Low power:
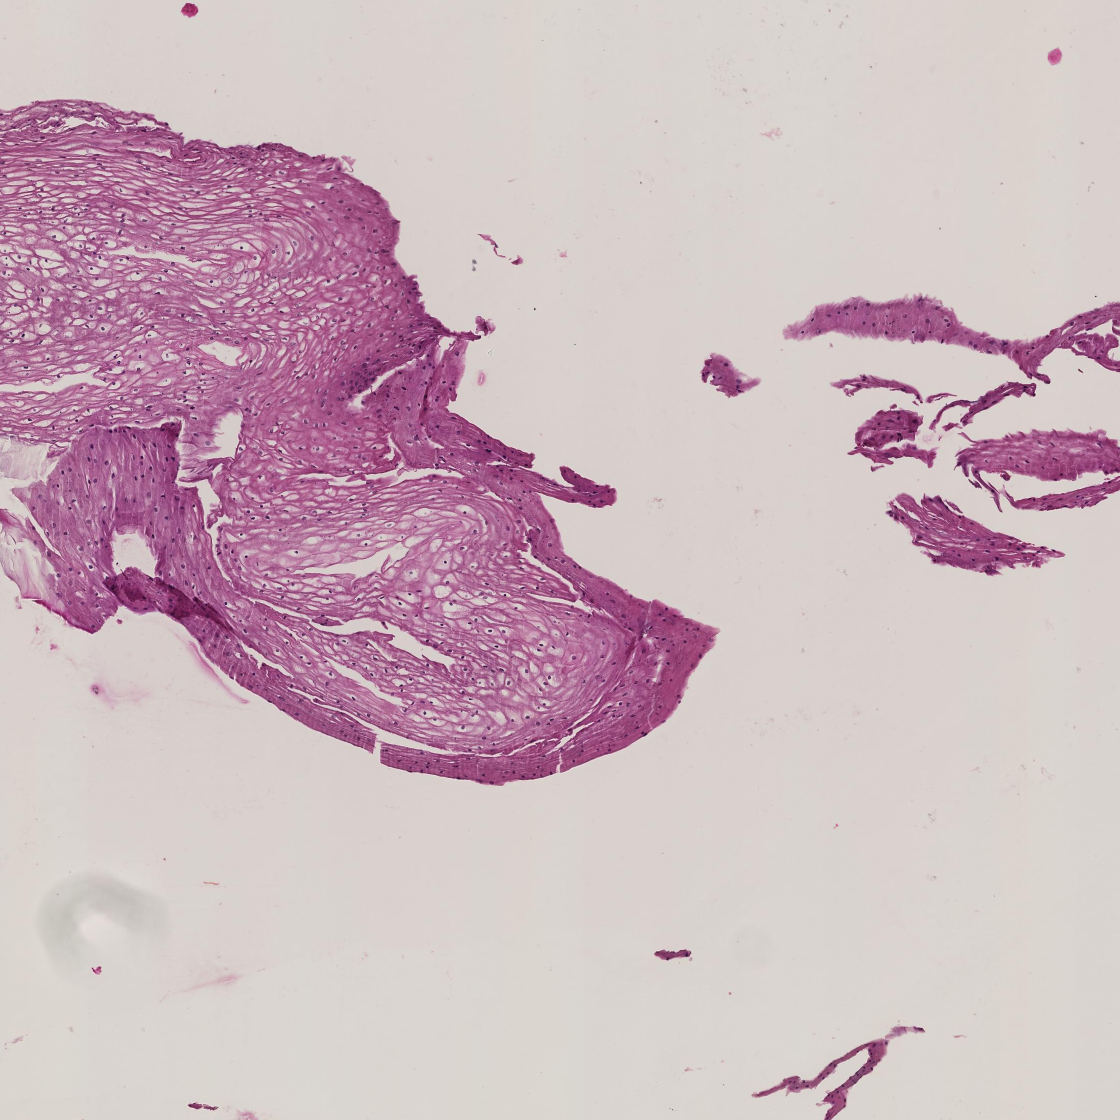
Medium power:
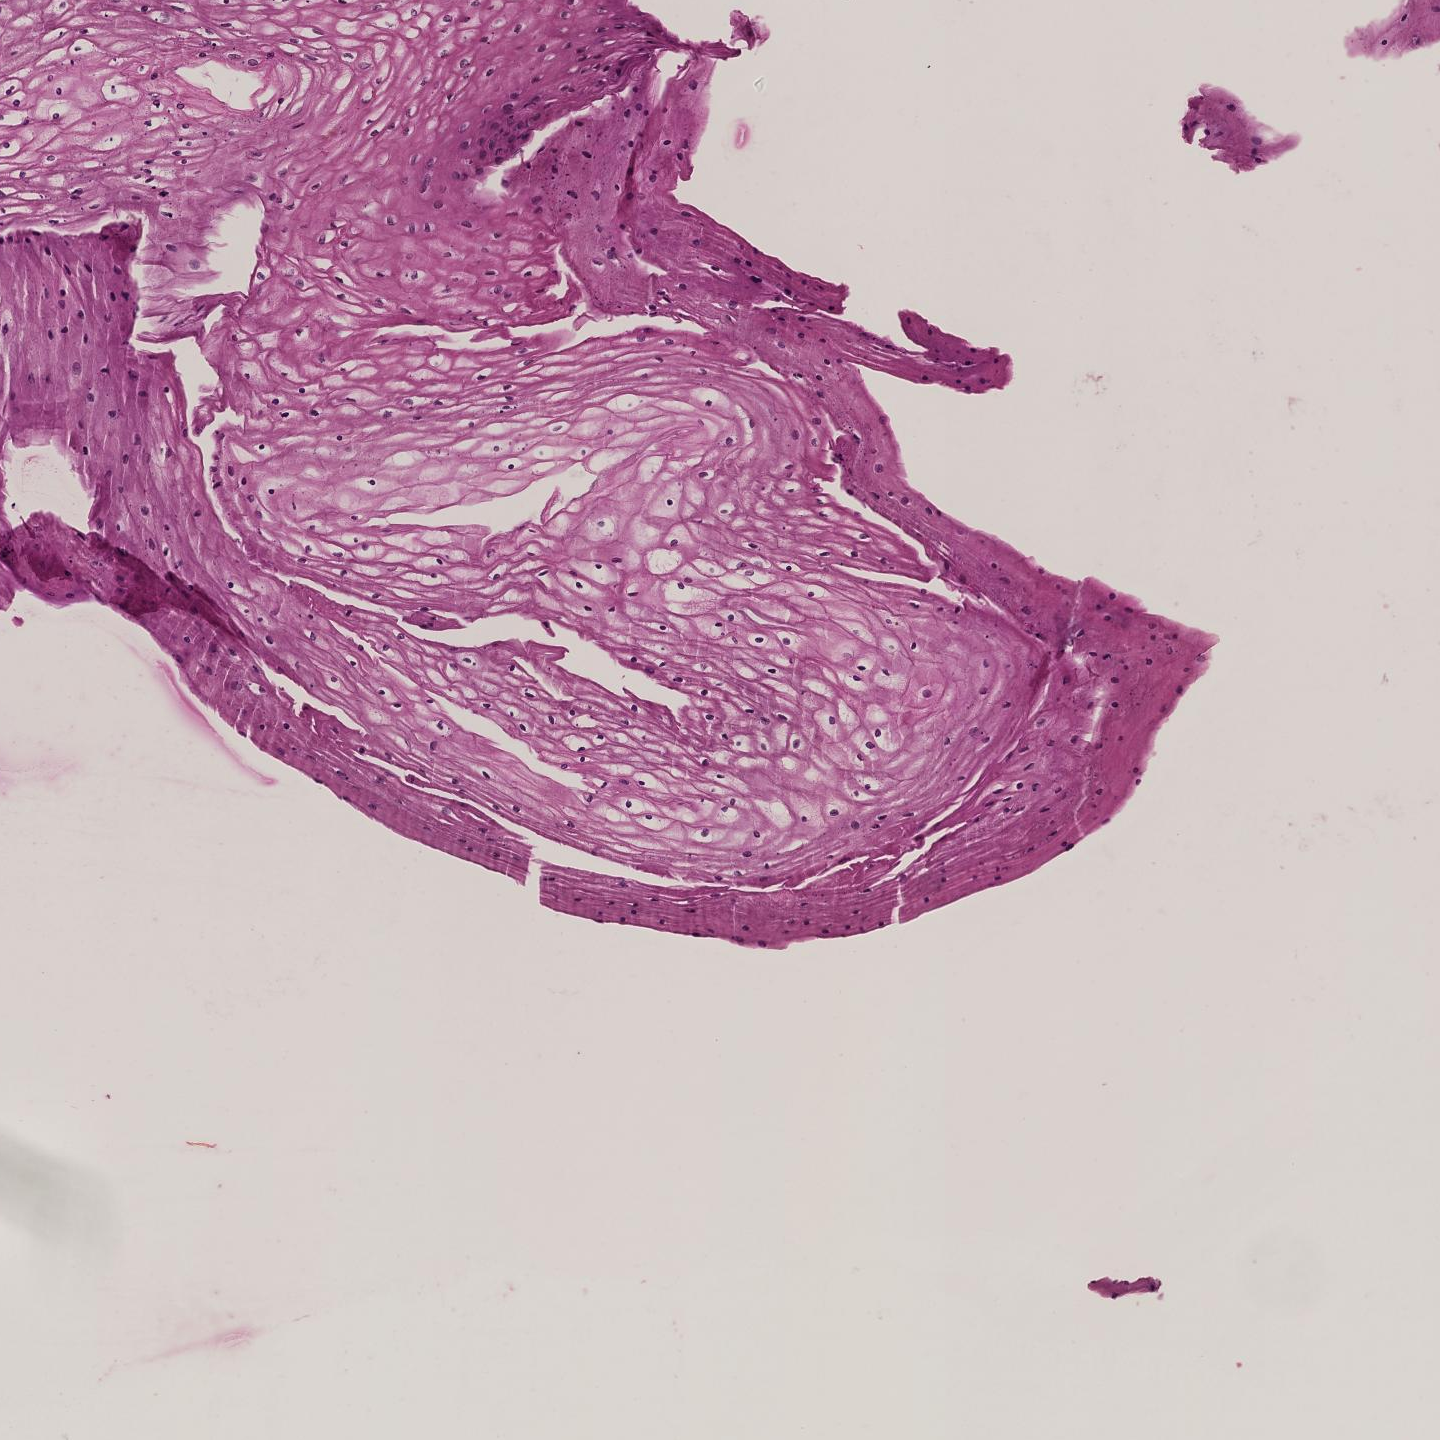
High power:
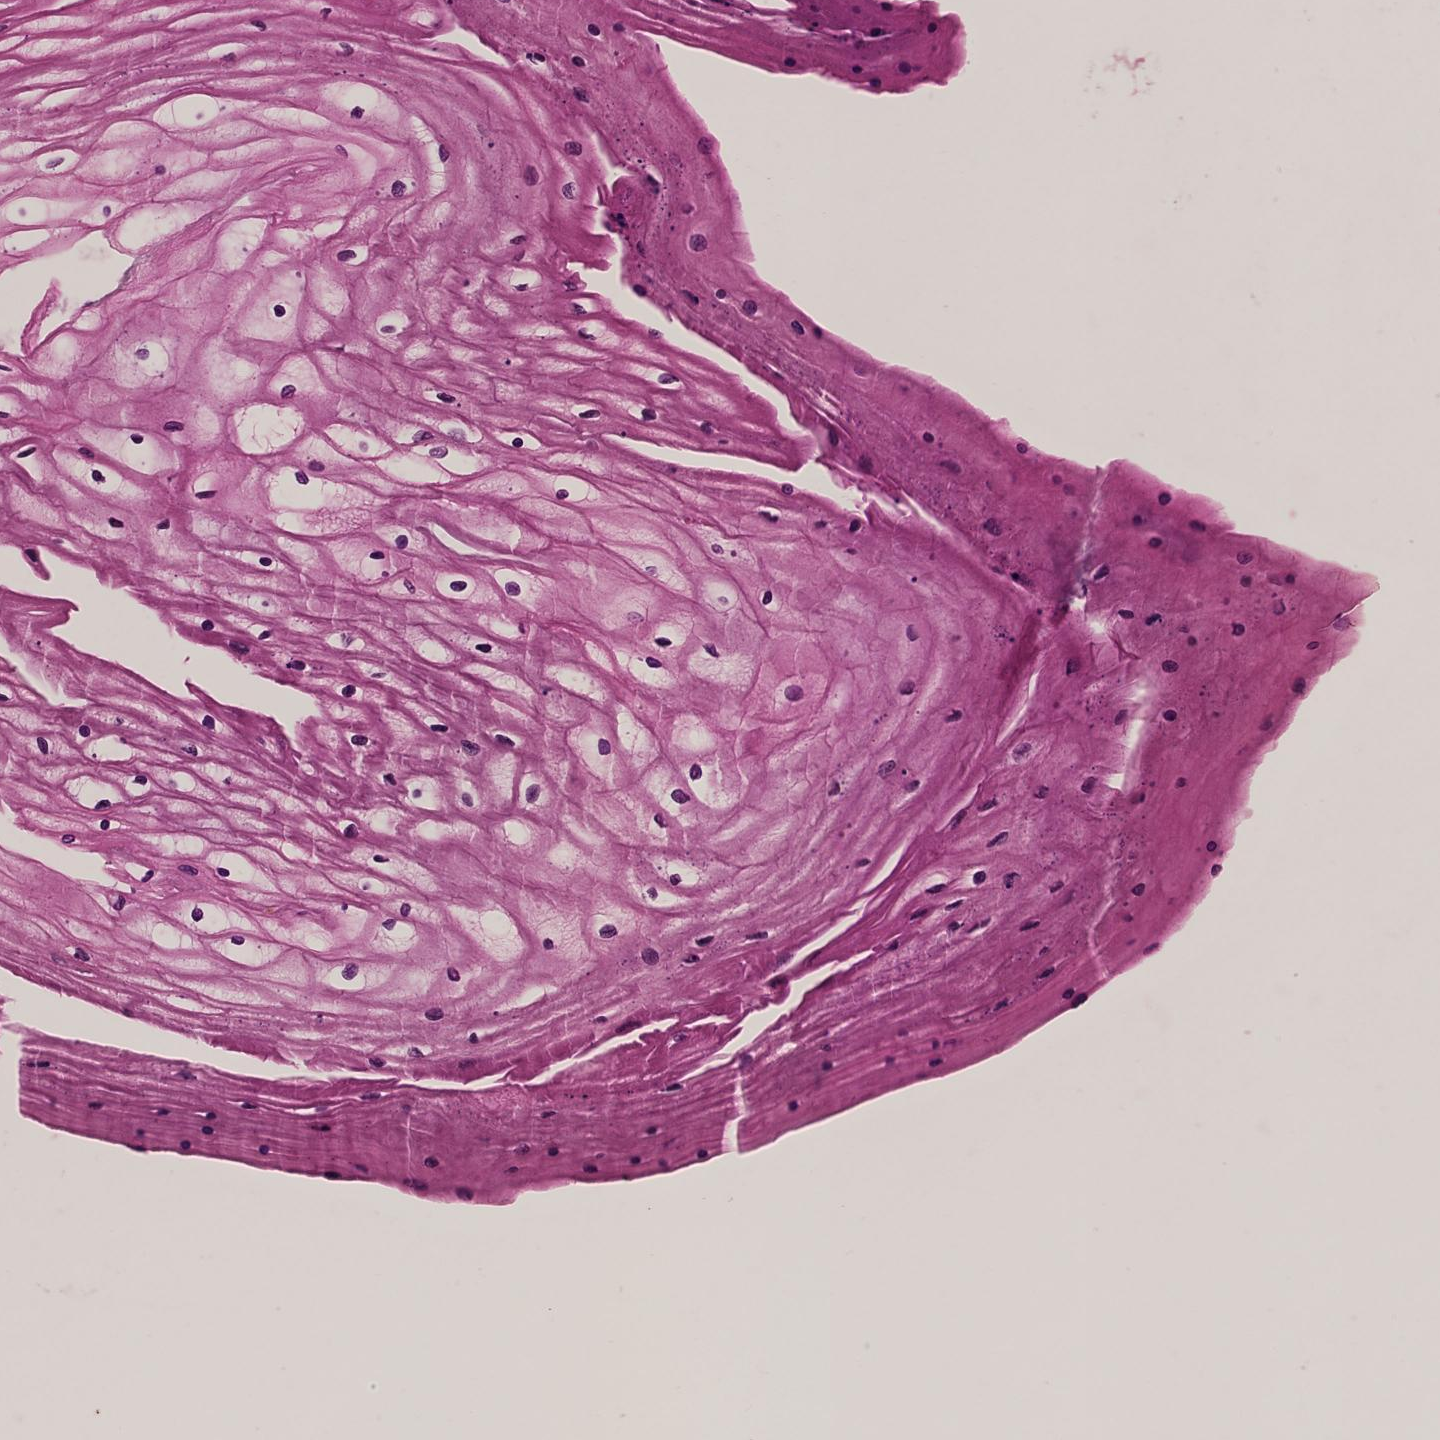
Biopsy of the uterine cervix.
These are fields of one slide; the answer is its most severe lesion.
Slide grade: benign (normal or subnormal).